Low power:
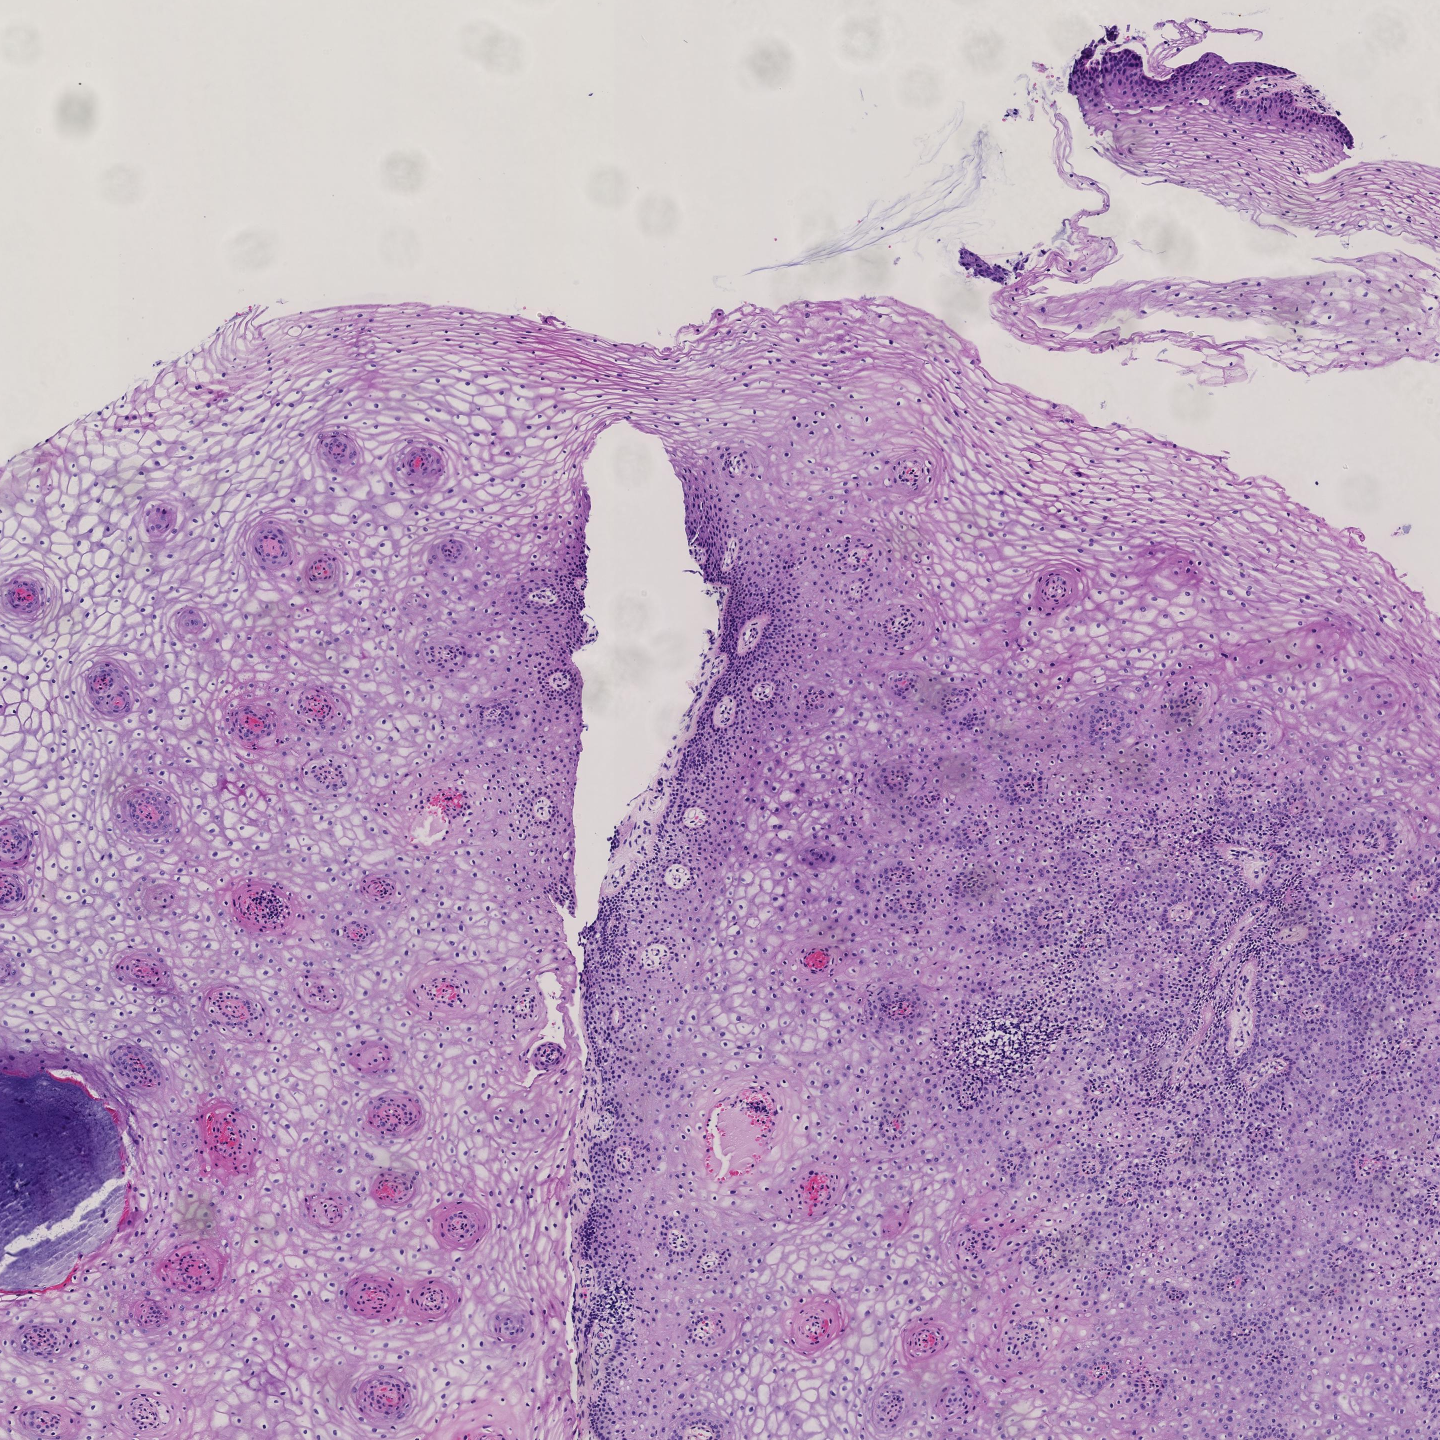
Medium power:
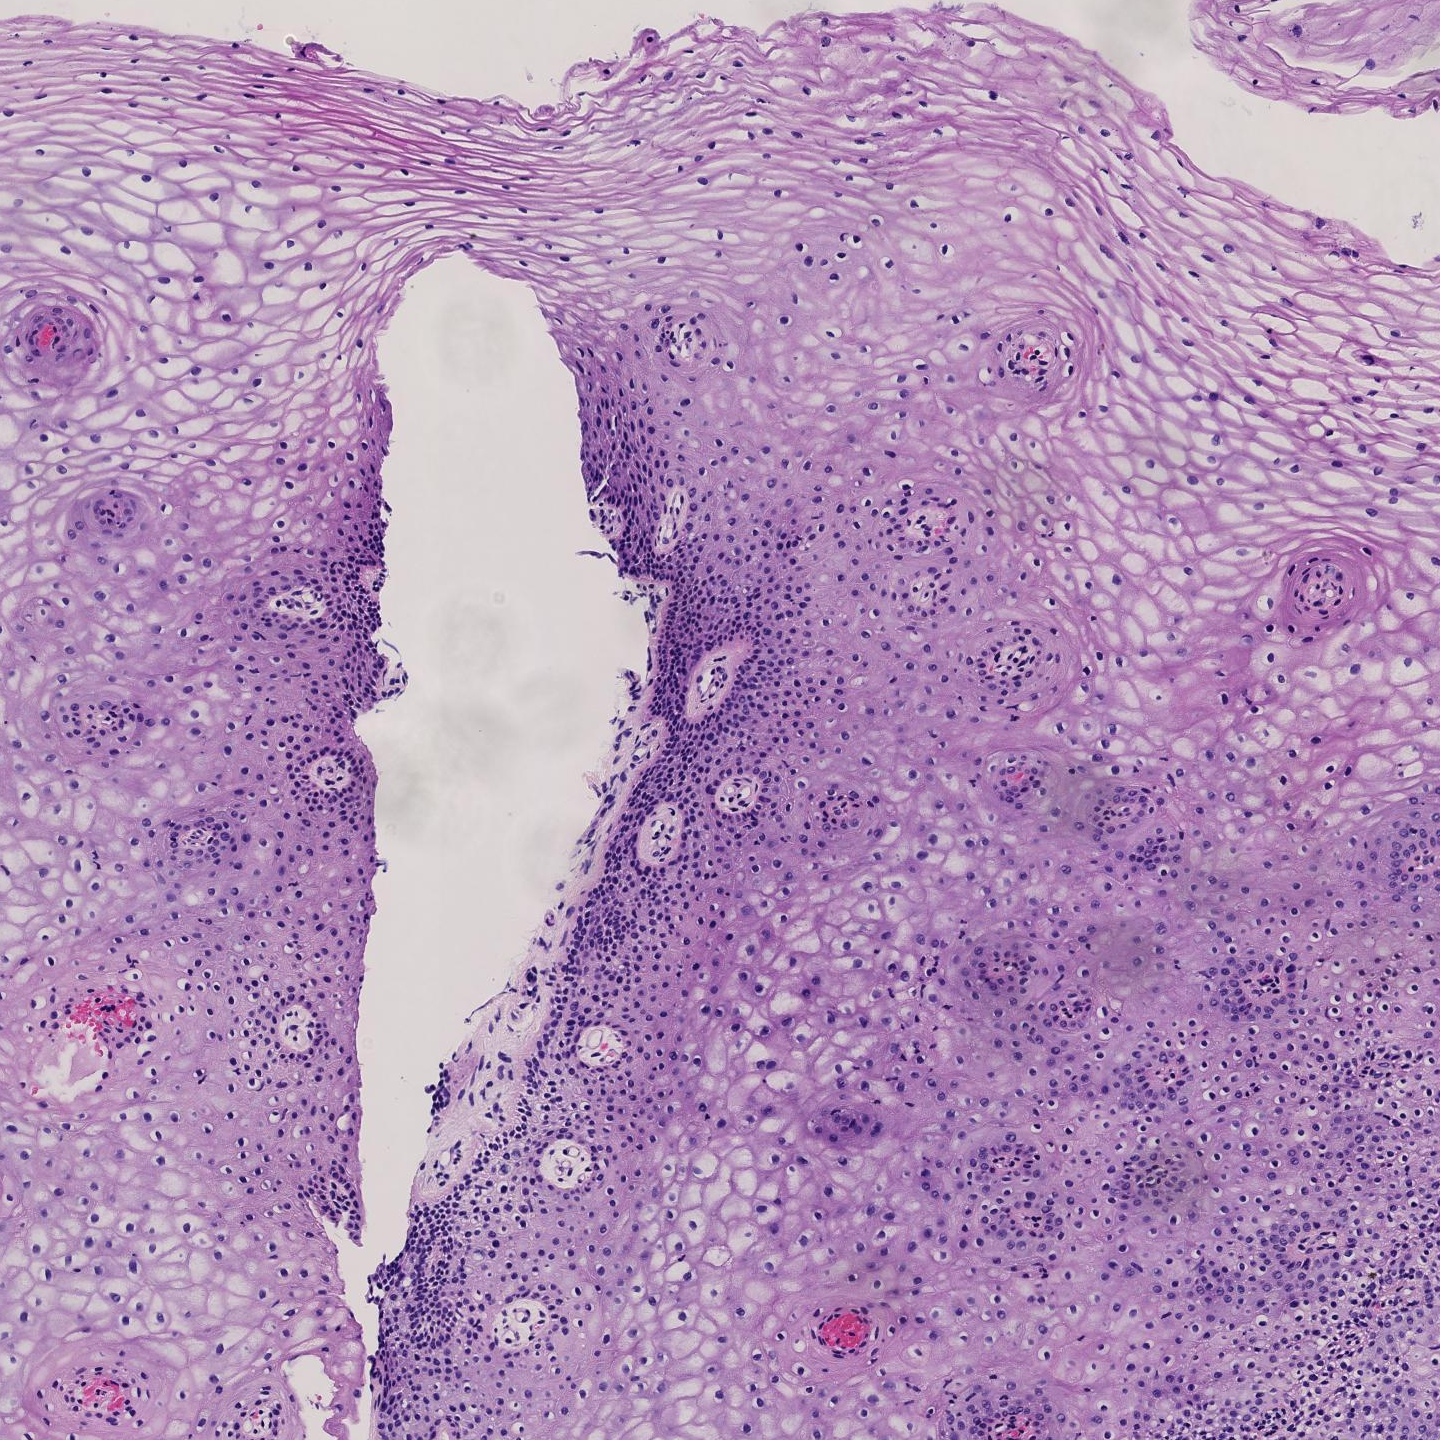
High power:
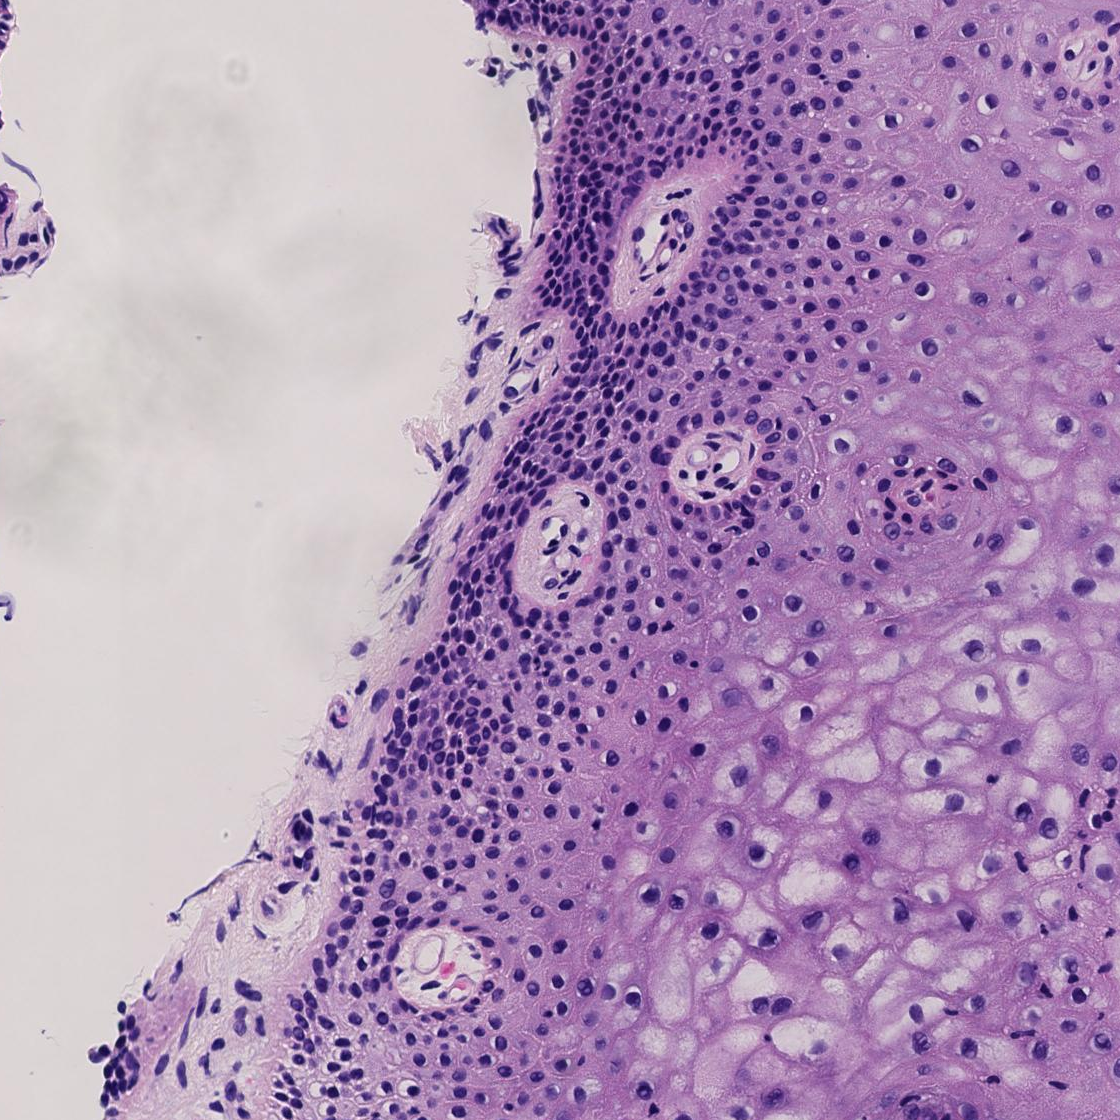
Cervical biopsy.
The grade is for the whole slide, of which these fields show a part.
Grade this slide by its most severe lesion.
Benign (normal or subnormal).